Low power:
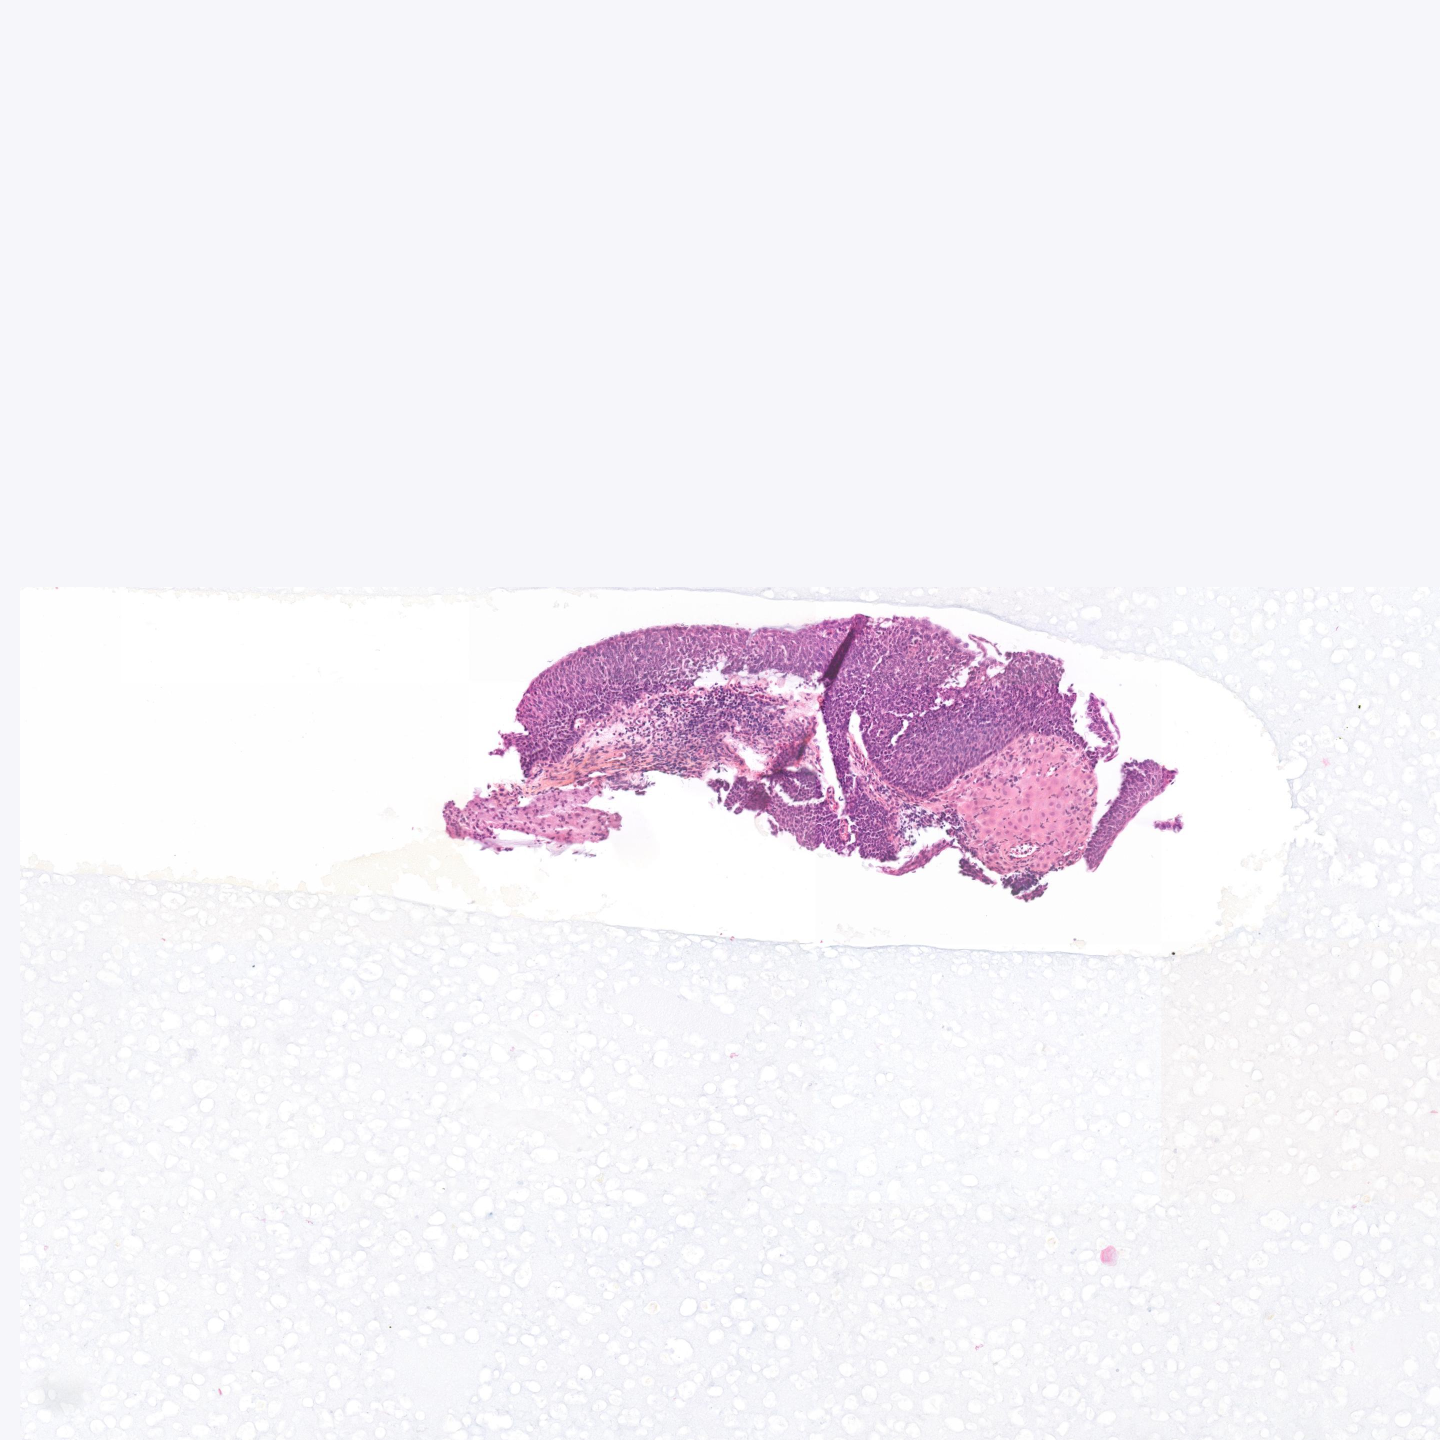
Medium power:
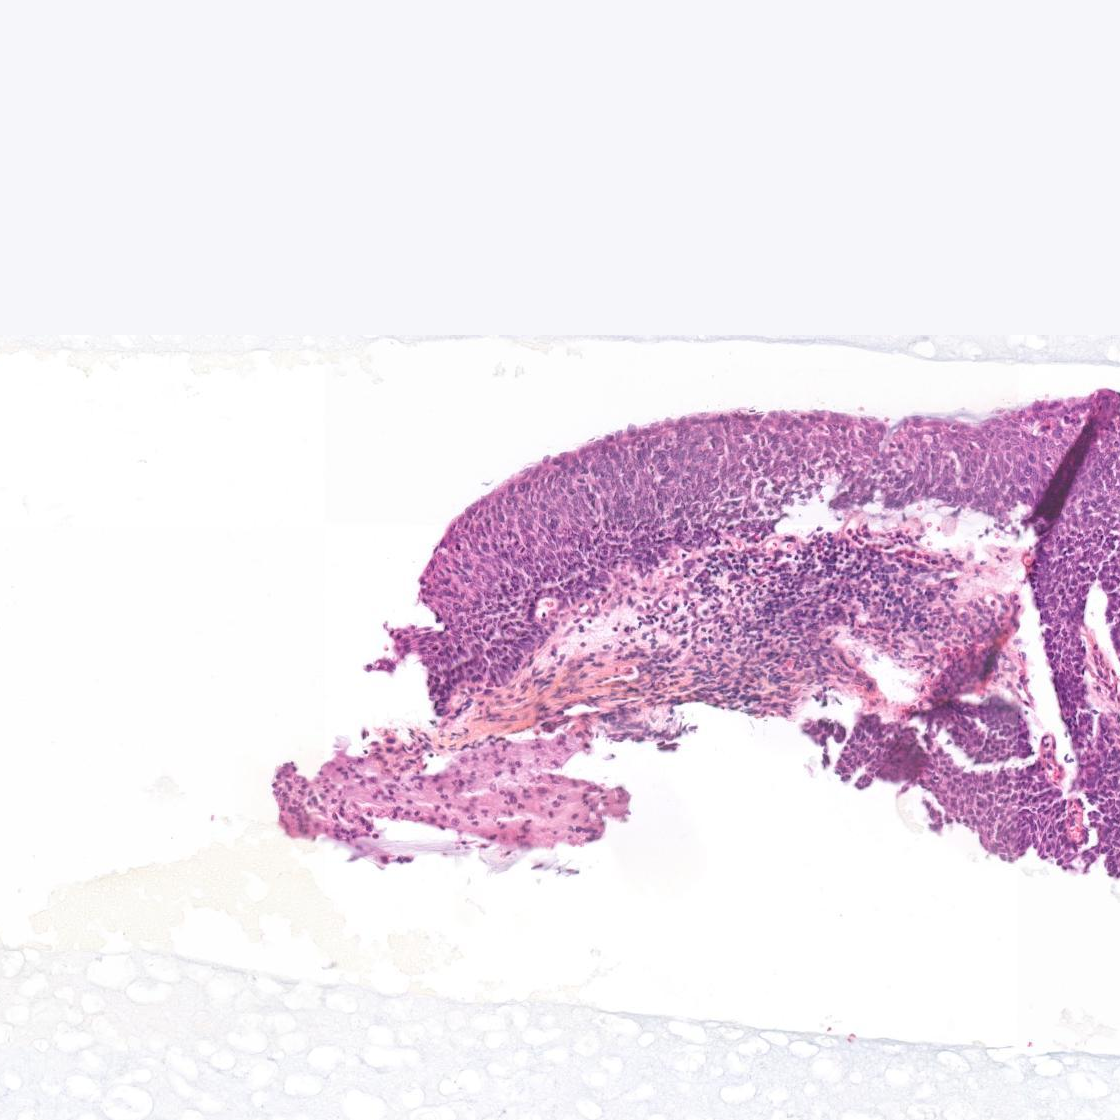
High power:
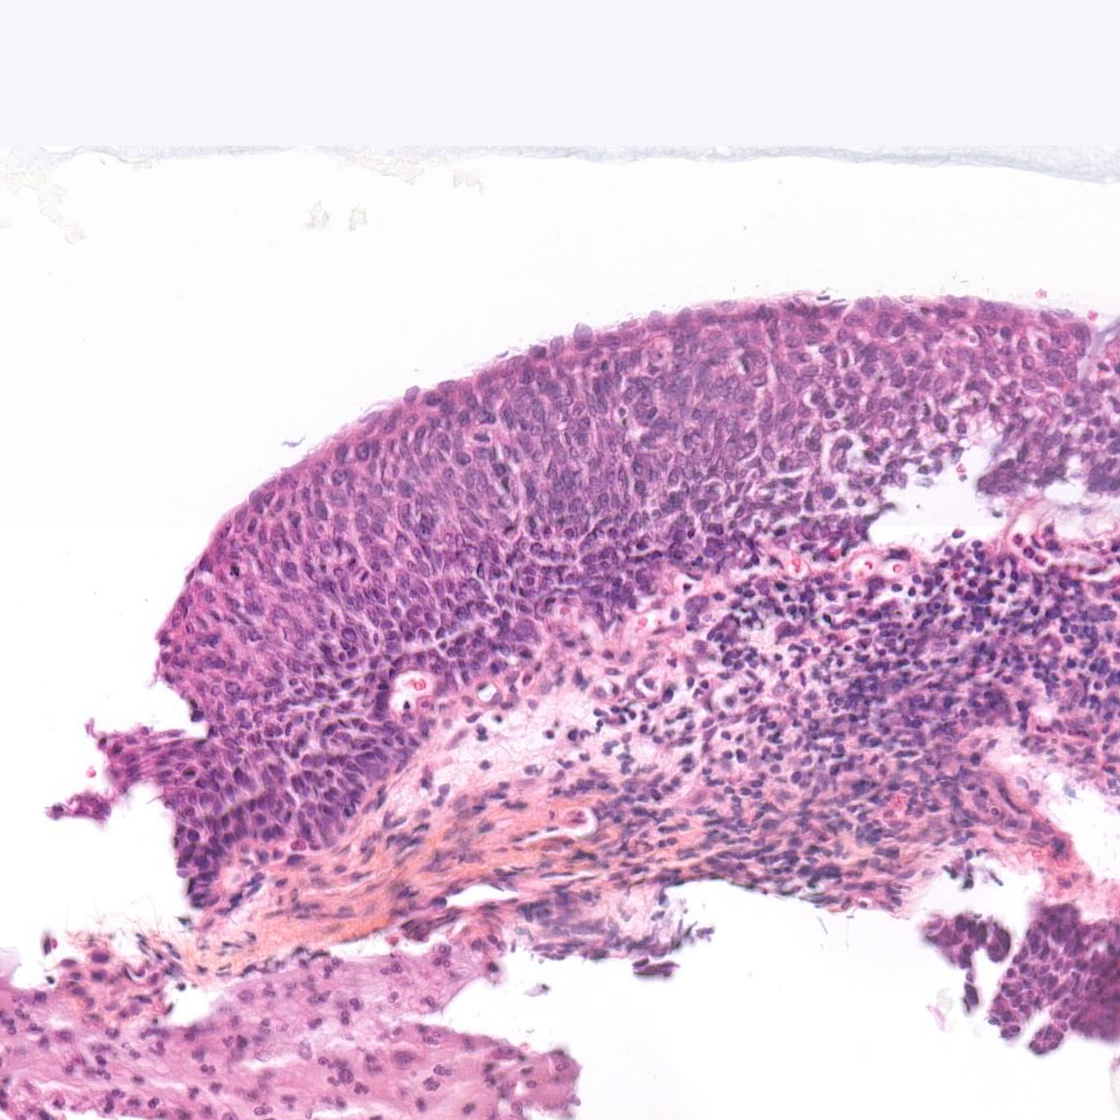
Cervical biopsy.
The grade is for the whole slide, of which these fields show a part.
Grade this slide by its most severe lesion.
Most severe finding on the slide: high-grade squamous intraepithelial lesion.